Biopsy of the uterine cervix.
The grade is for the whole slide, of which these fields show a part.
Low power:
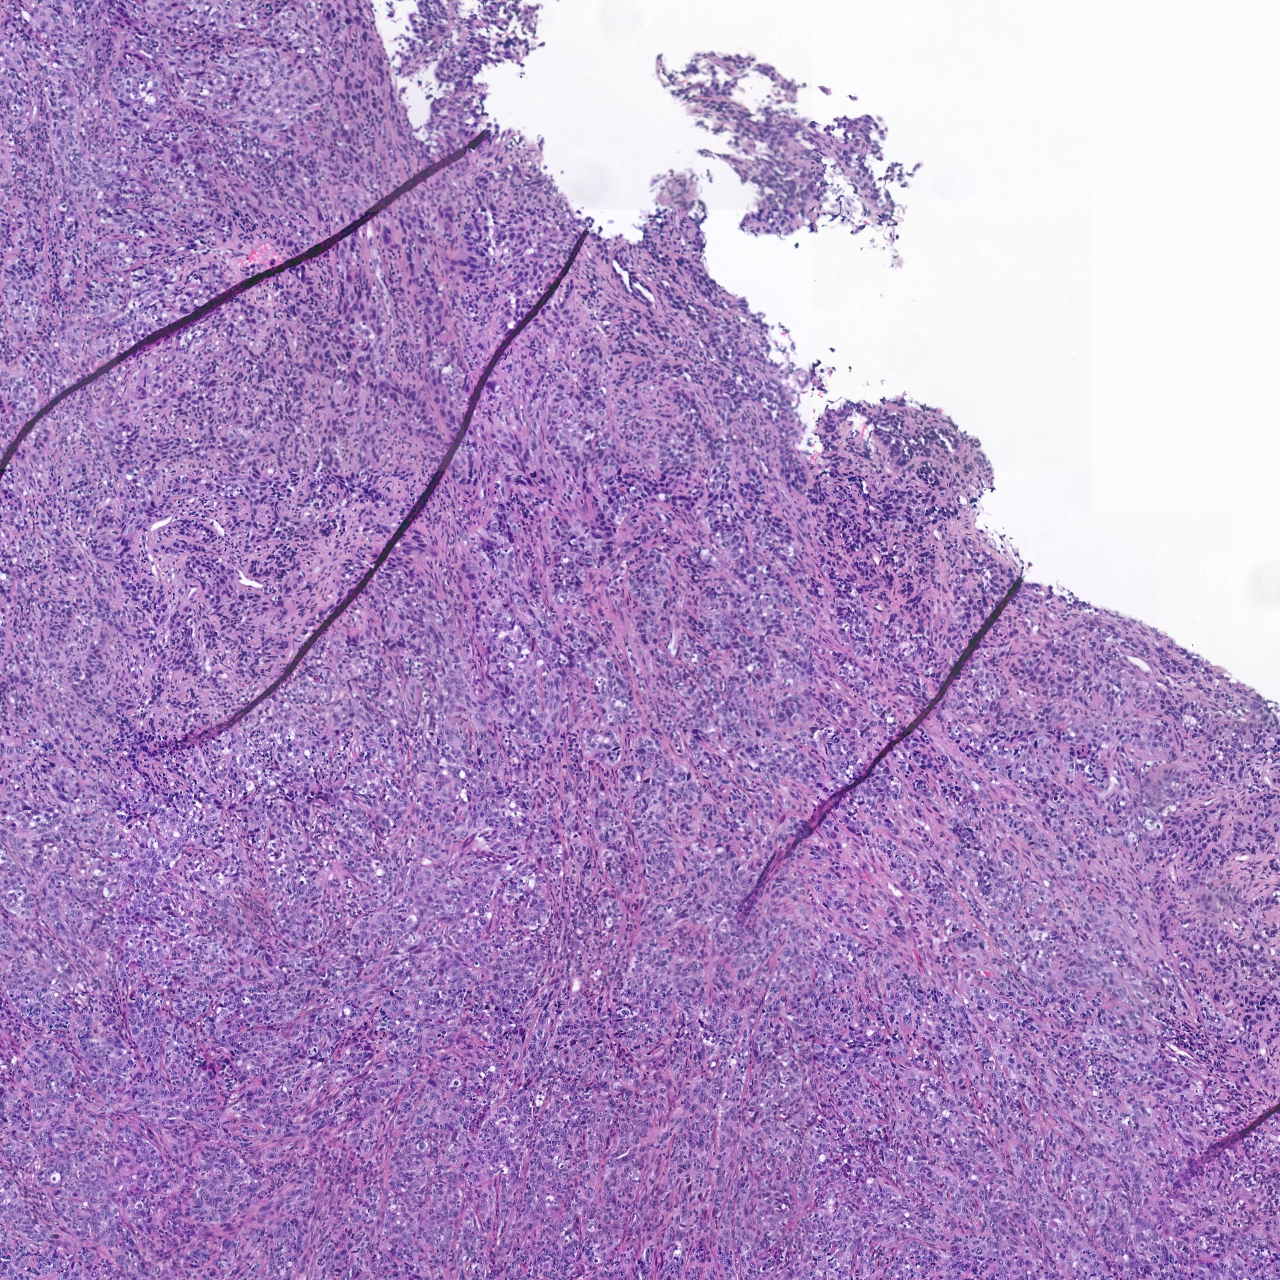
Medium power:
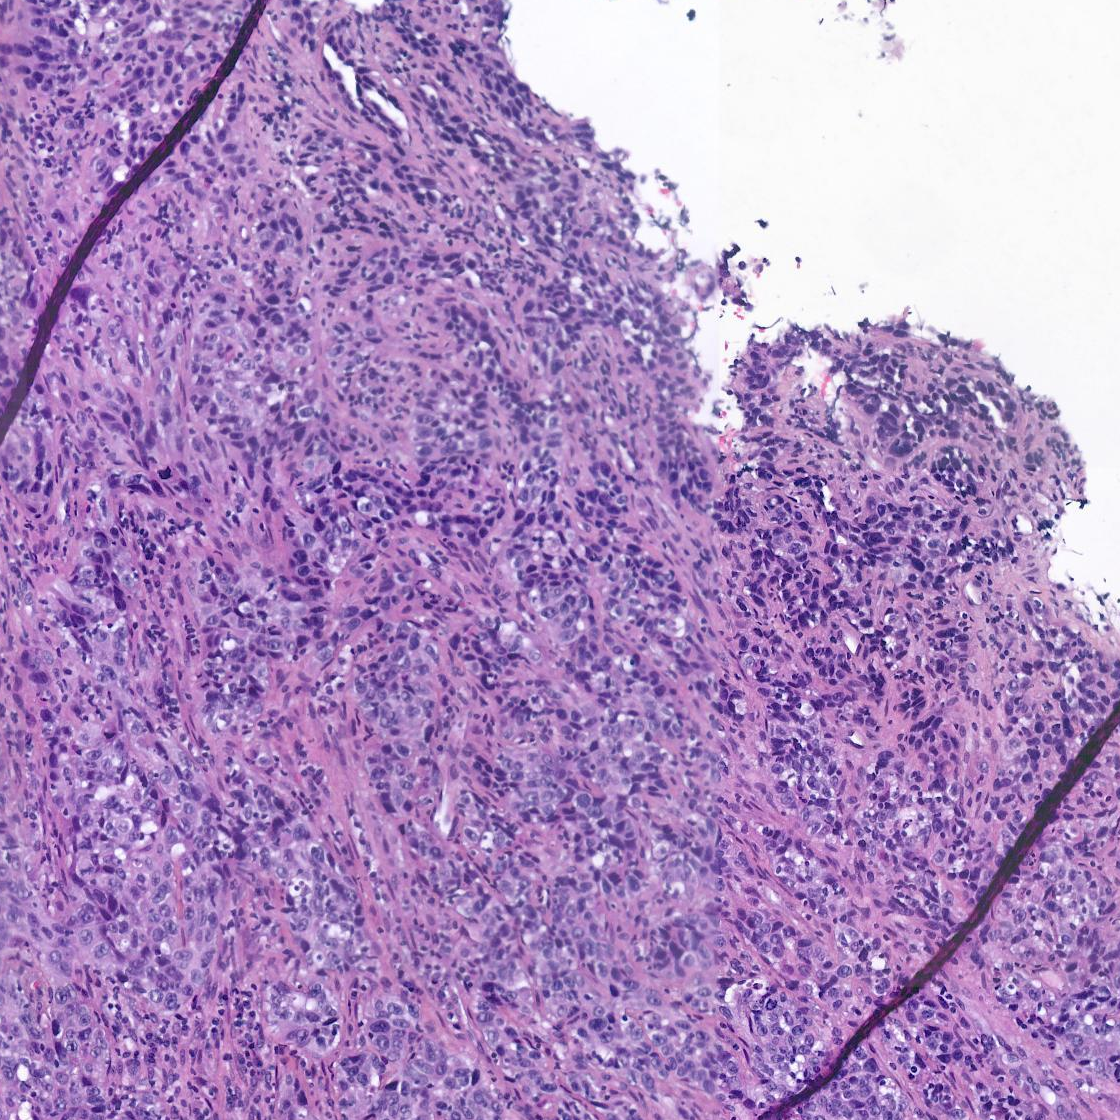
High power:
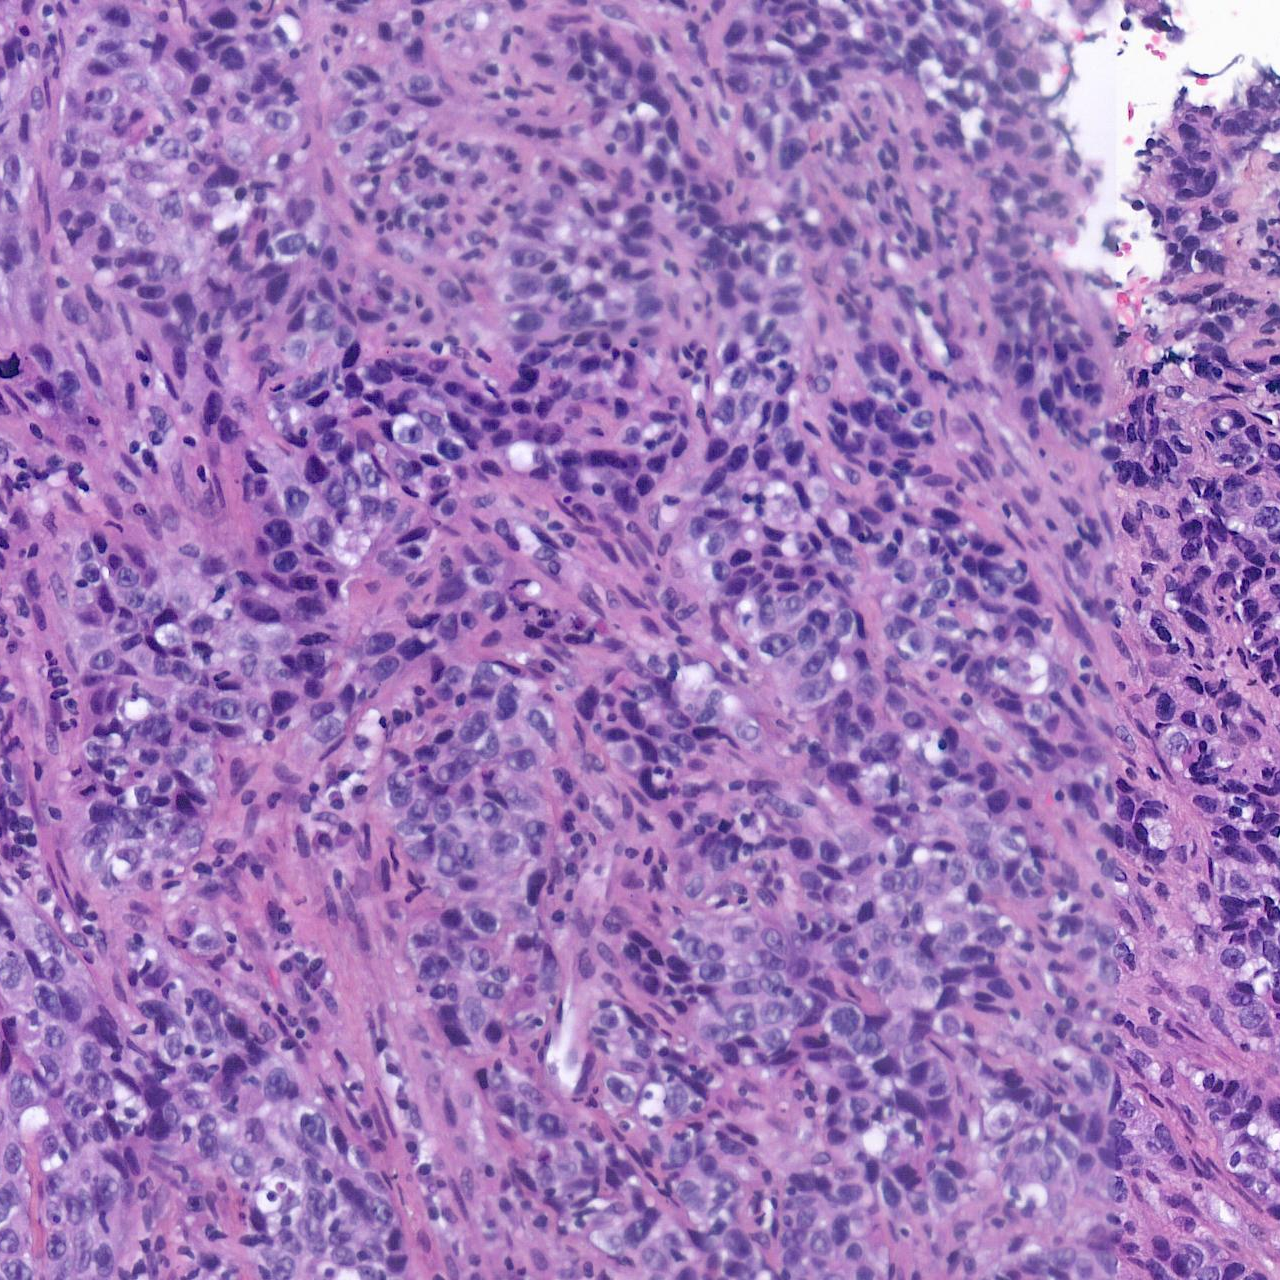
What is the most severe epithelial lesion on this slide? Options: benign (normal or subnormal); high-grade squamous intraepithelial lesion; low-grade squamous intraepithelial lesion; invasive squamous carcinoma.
Invasive squamous carcinoma.